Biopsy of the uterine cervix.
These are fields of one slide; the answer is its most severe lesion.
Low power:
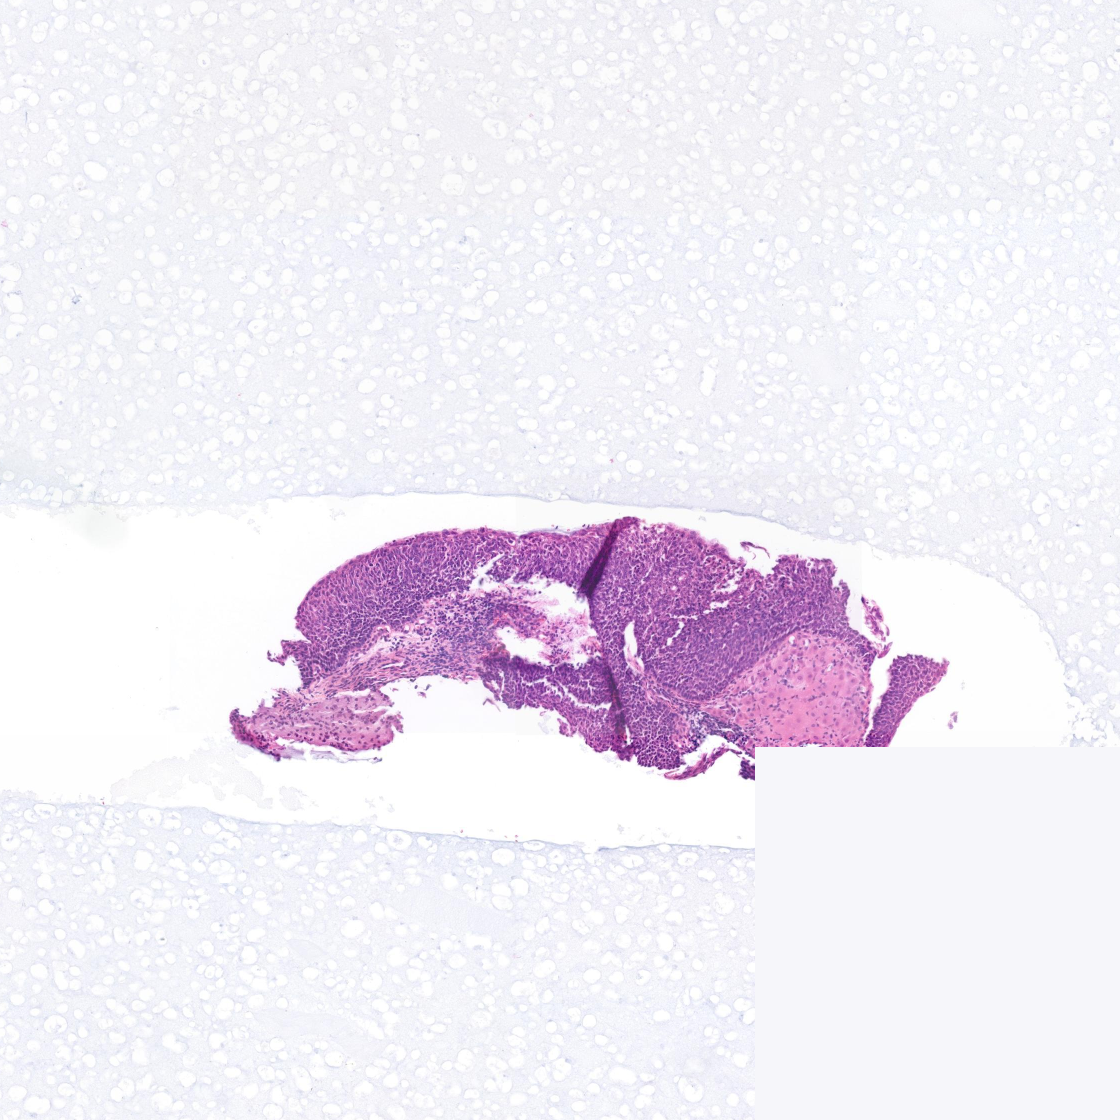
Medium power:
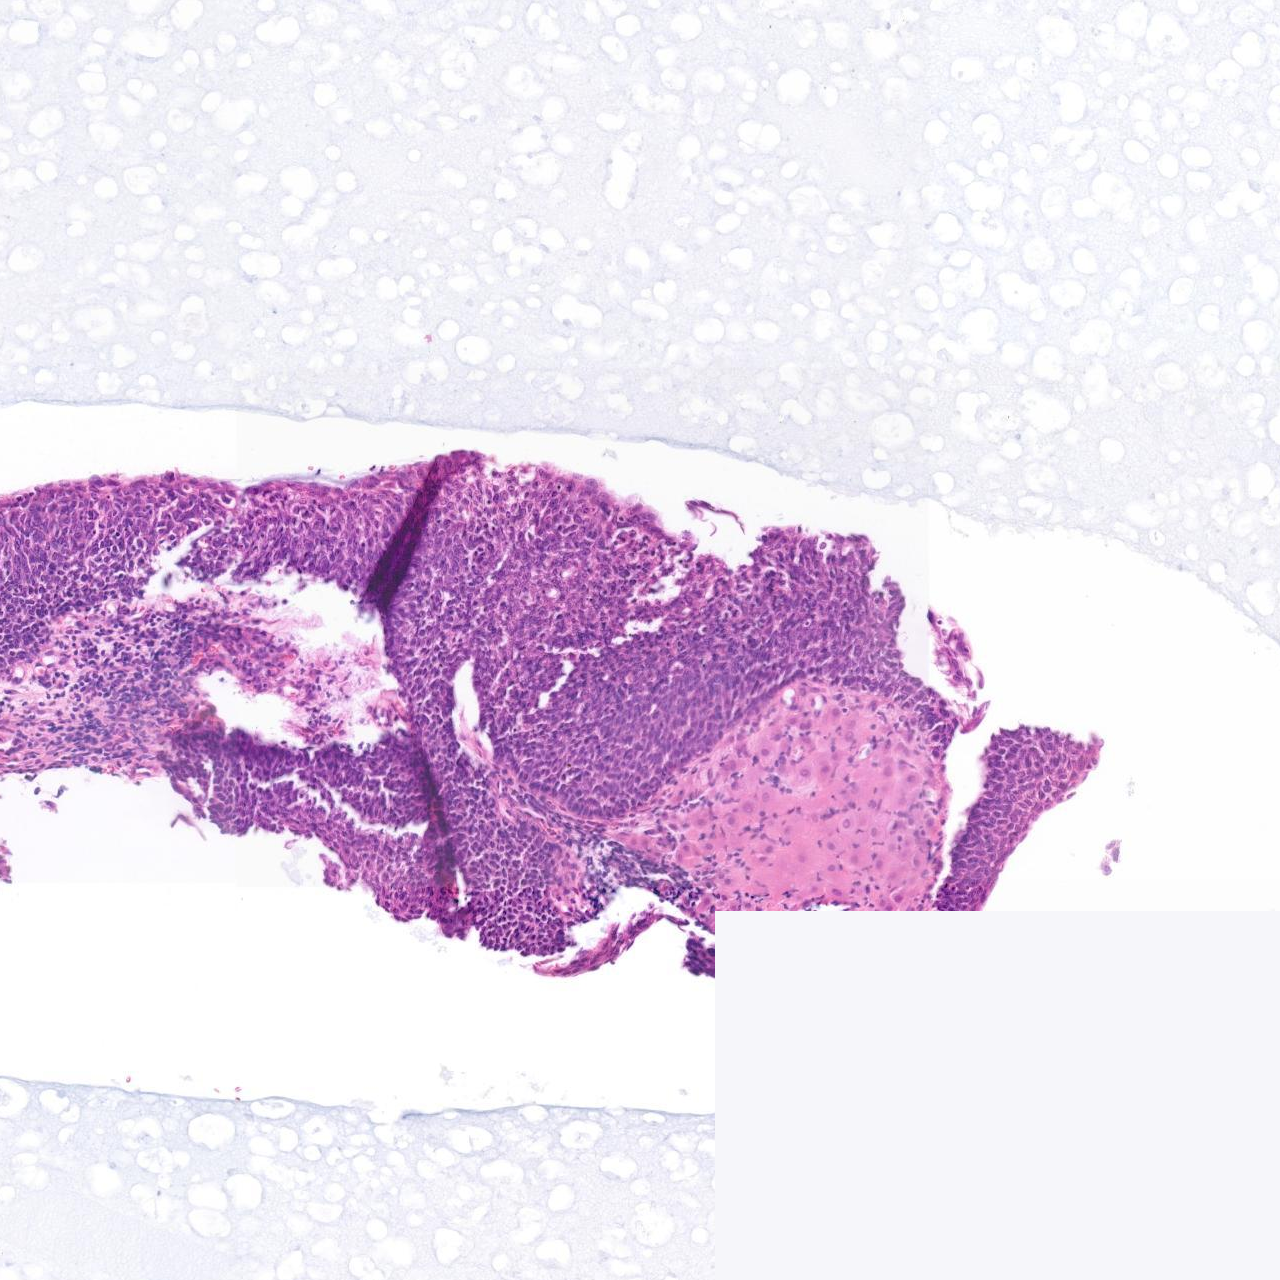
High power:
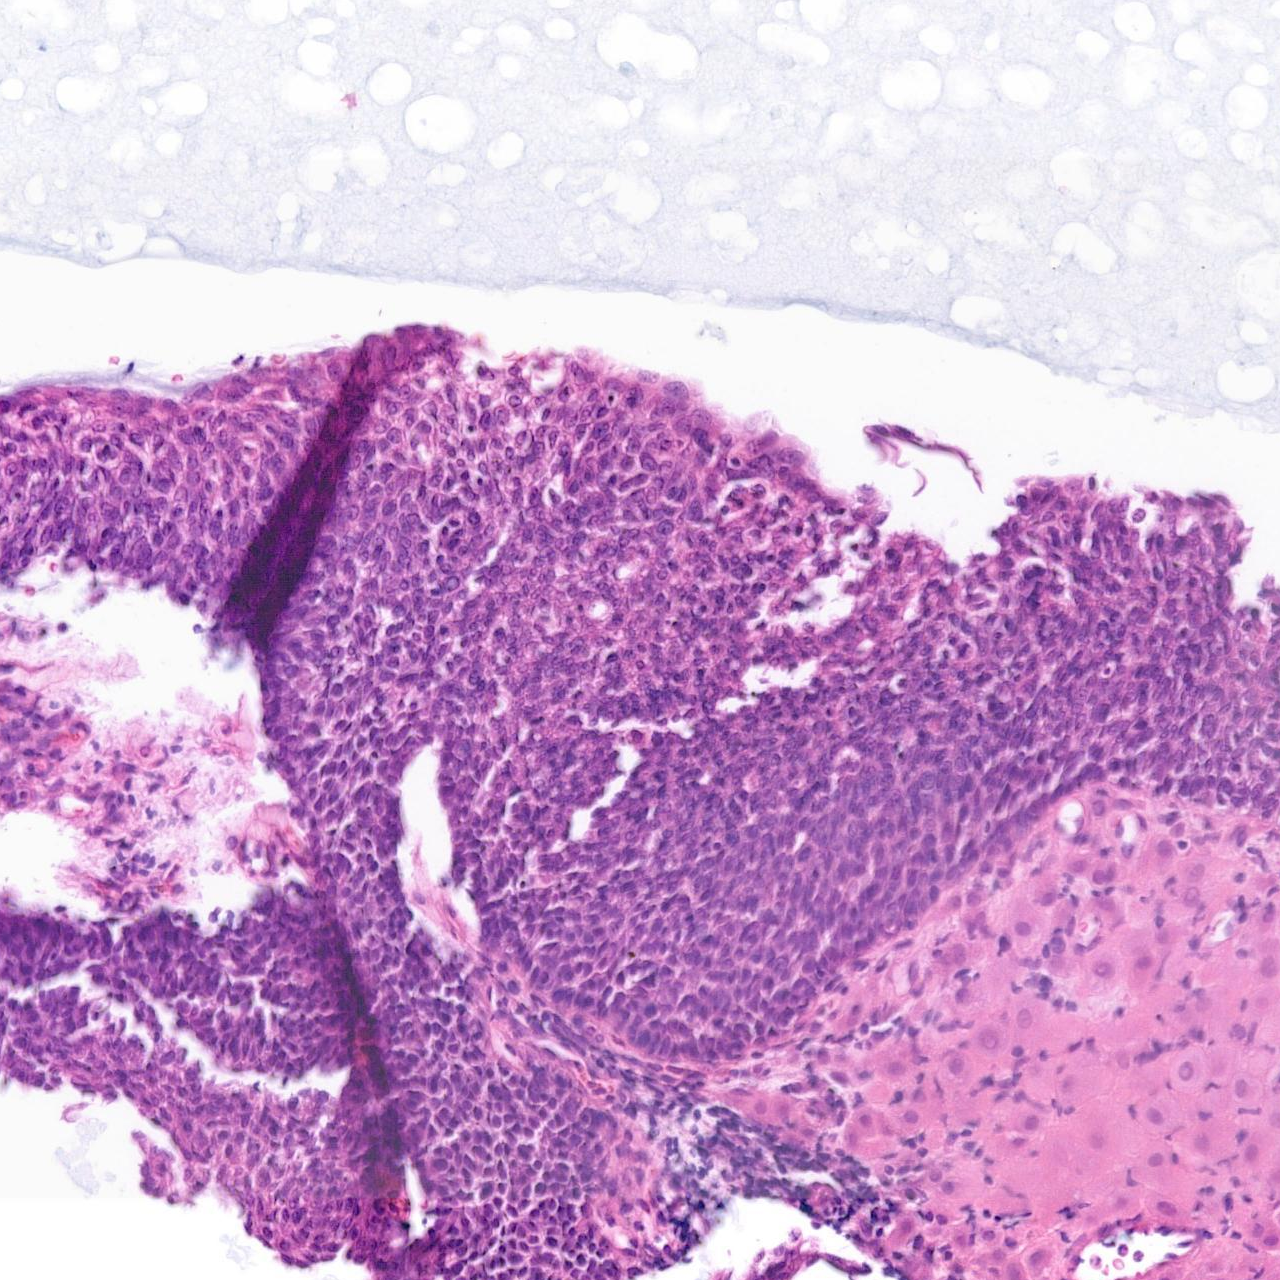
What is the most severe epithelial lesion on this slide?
Slide grade: high-grade squamous intraepithelial lesion.